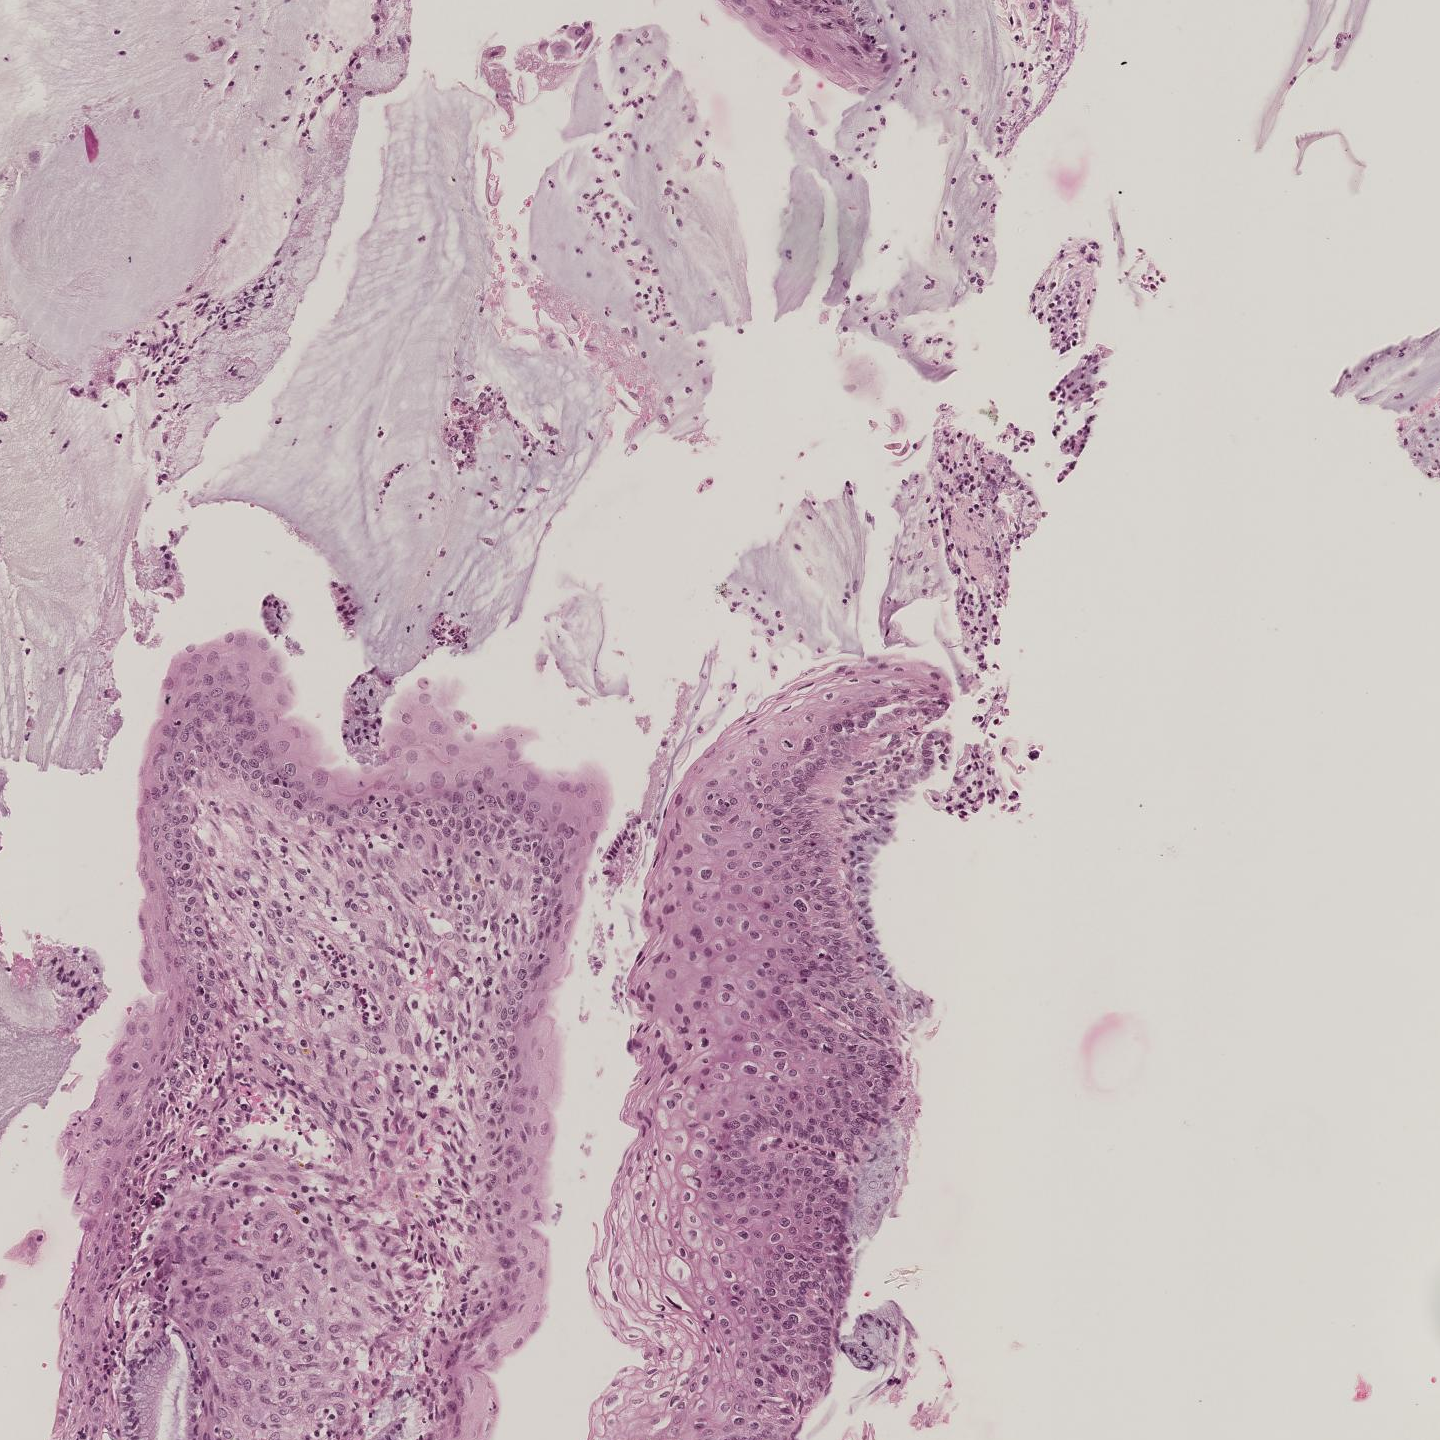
Cervical biopsy.
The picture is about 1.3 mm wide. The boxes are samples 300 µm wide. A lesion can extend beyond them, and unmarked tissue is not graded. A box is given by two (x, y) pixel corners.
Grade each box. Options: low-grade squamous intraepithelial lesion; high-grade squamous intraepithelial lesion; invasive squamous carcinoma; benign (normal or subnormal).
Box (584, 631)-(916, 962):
Low-grade squamous intraepithelial lesion.
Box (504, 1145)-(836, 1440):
Low-grade squamous intraepithelial lesion.